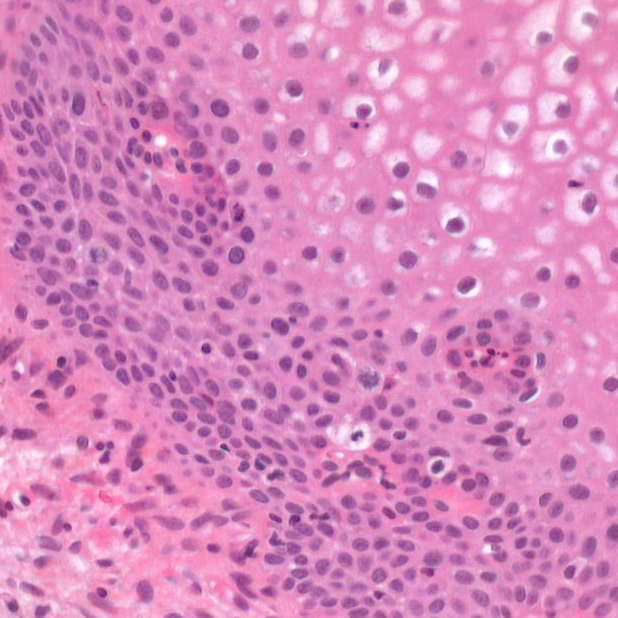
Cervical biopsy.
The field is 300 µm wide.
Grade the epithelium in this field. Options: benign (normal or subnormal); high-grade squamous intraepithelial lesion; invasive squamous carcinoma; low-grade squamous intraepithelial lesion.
Benign (normal or subnormal).